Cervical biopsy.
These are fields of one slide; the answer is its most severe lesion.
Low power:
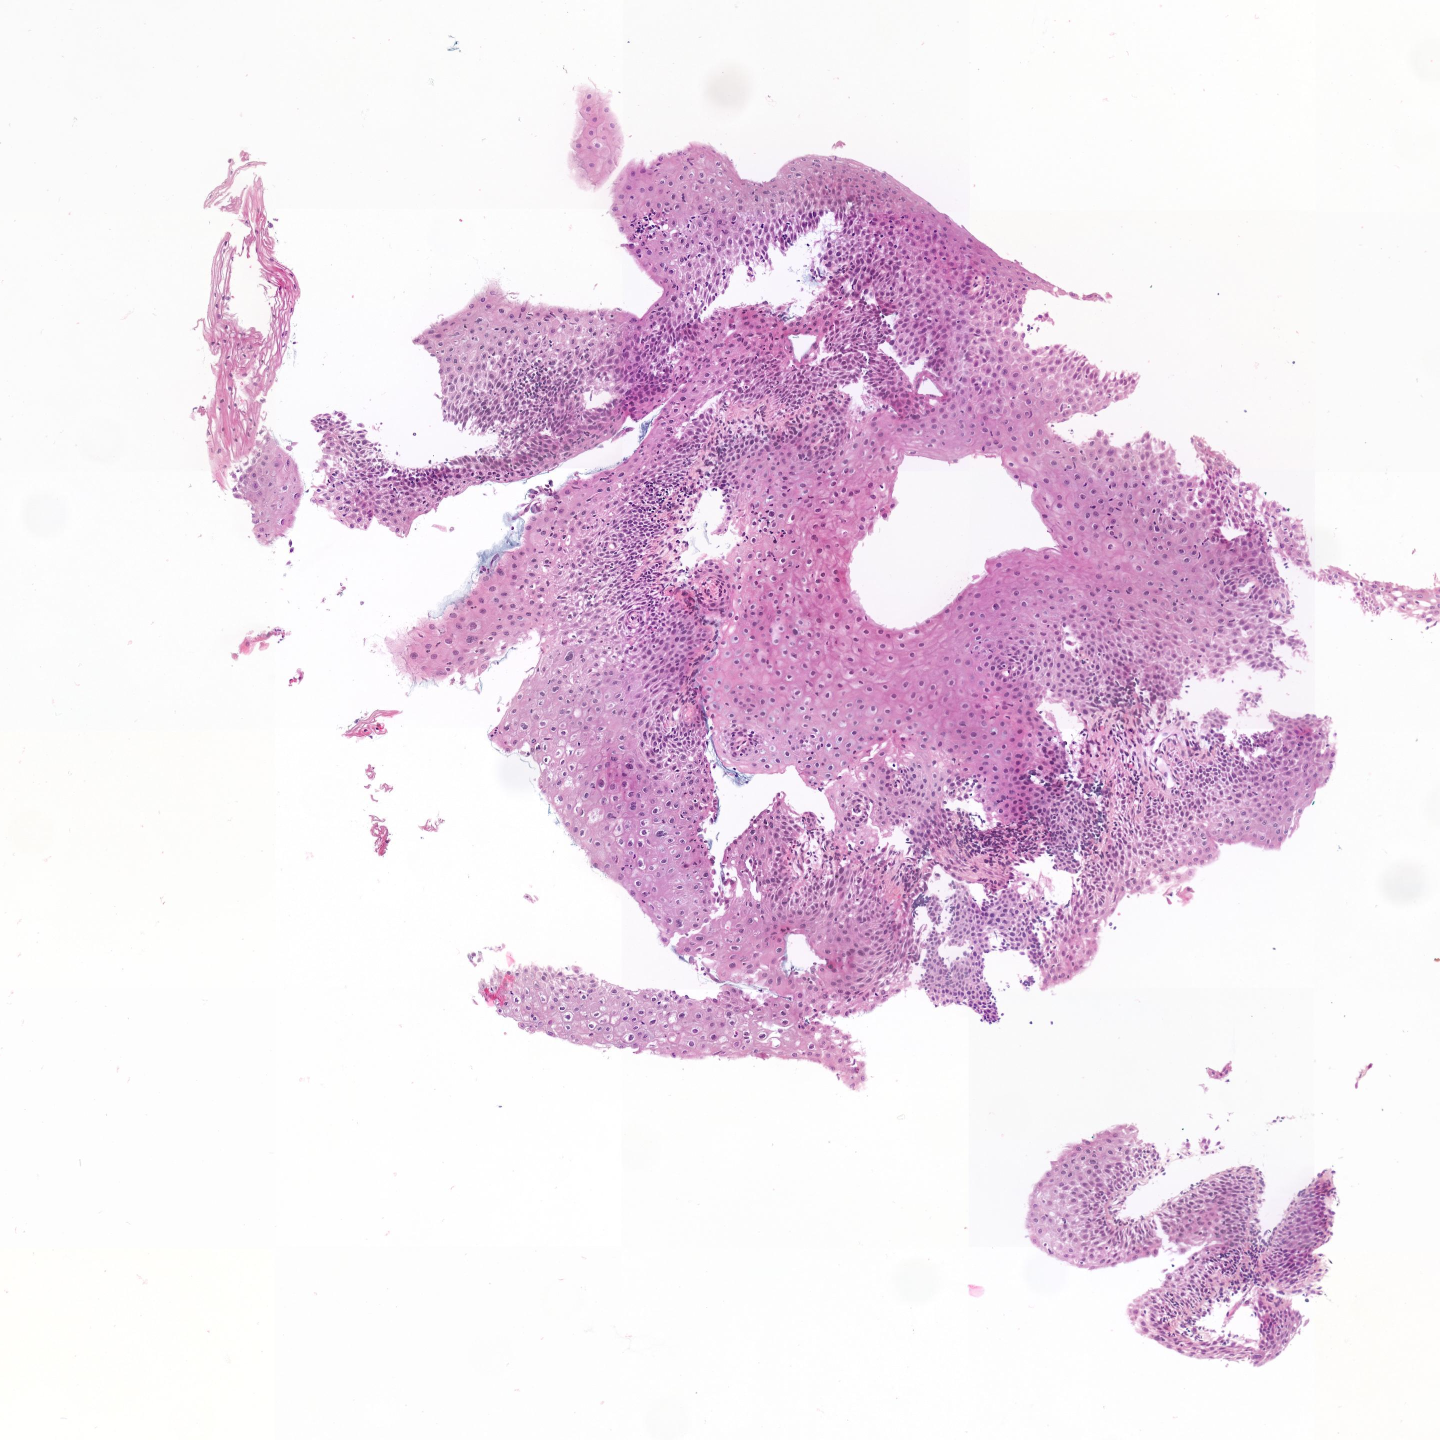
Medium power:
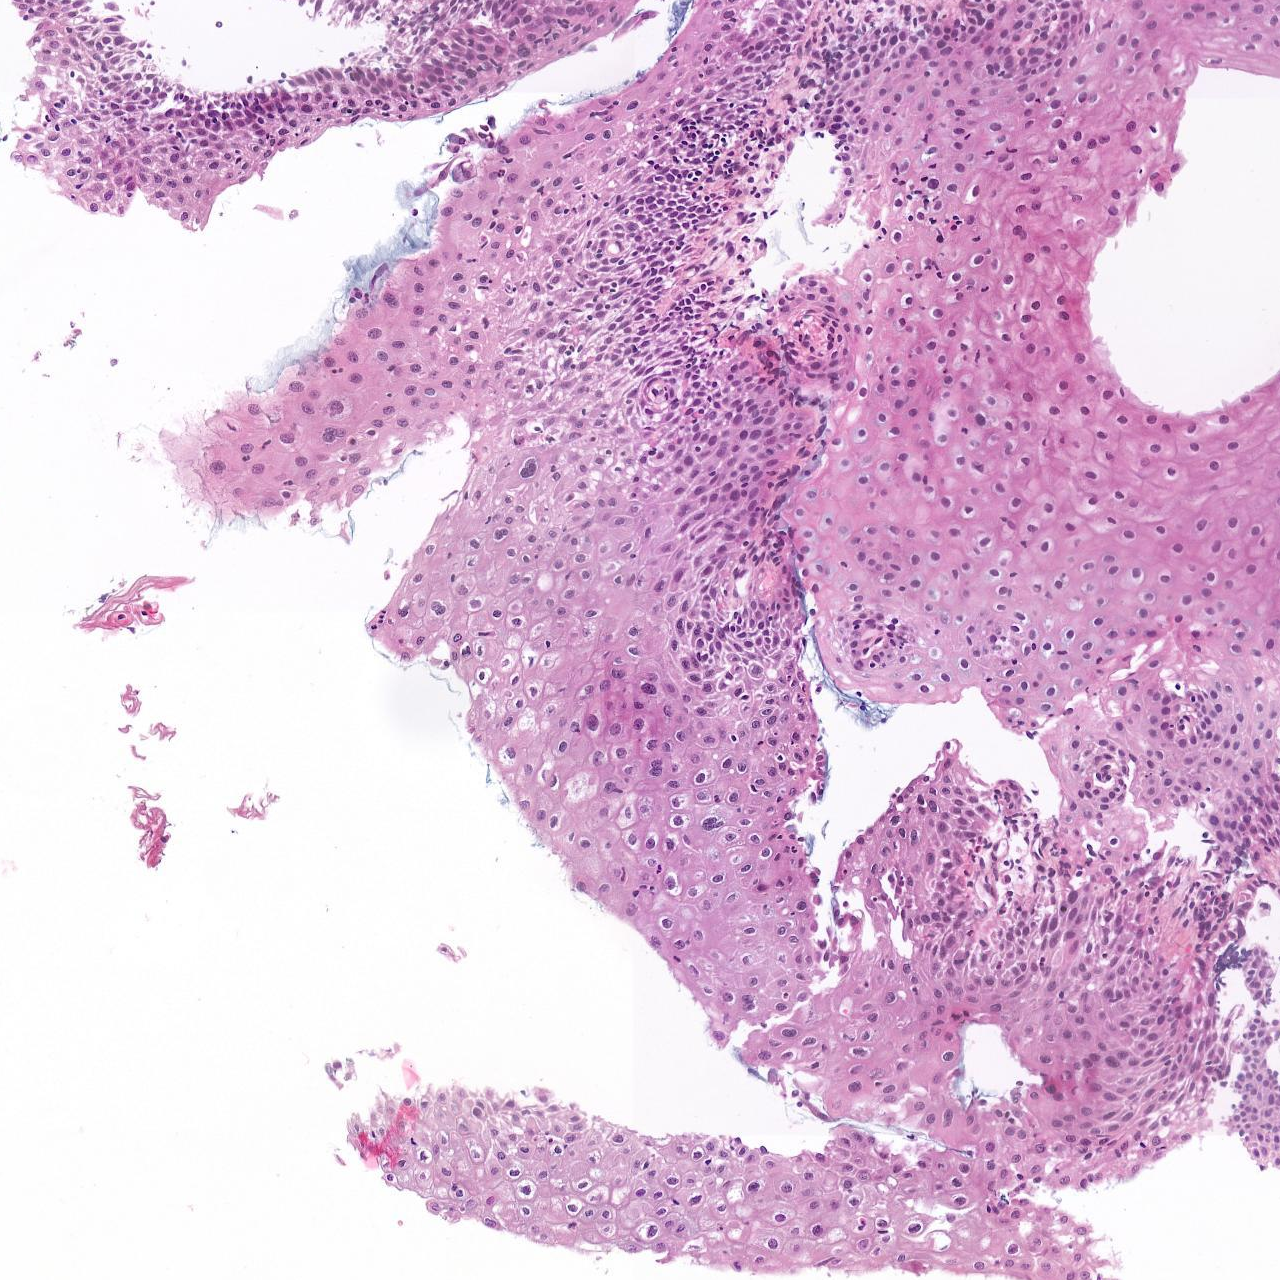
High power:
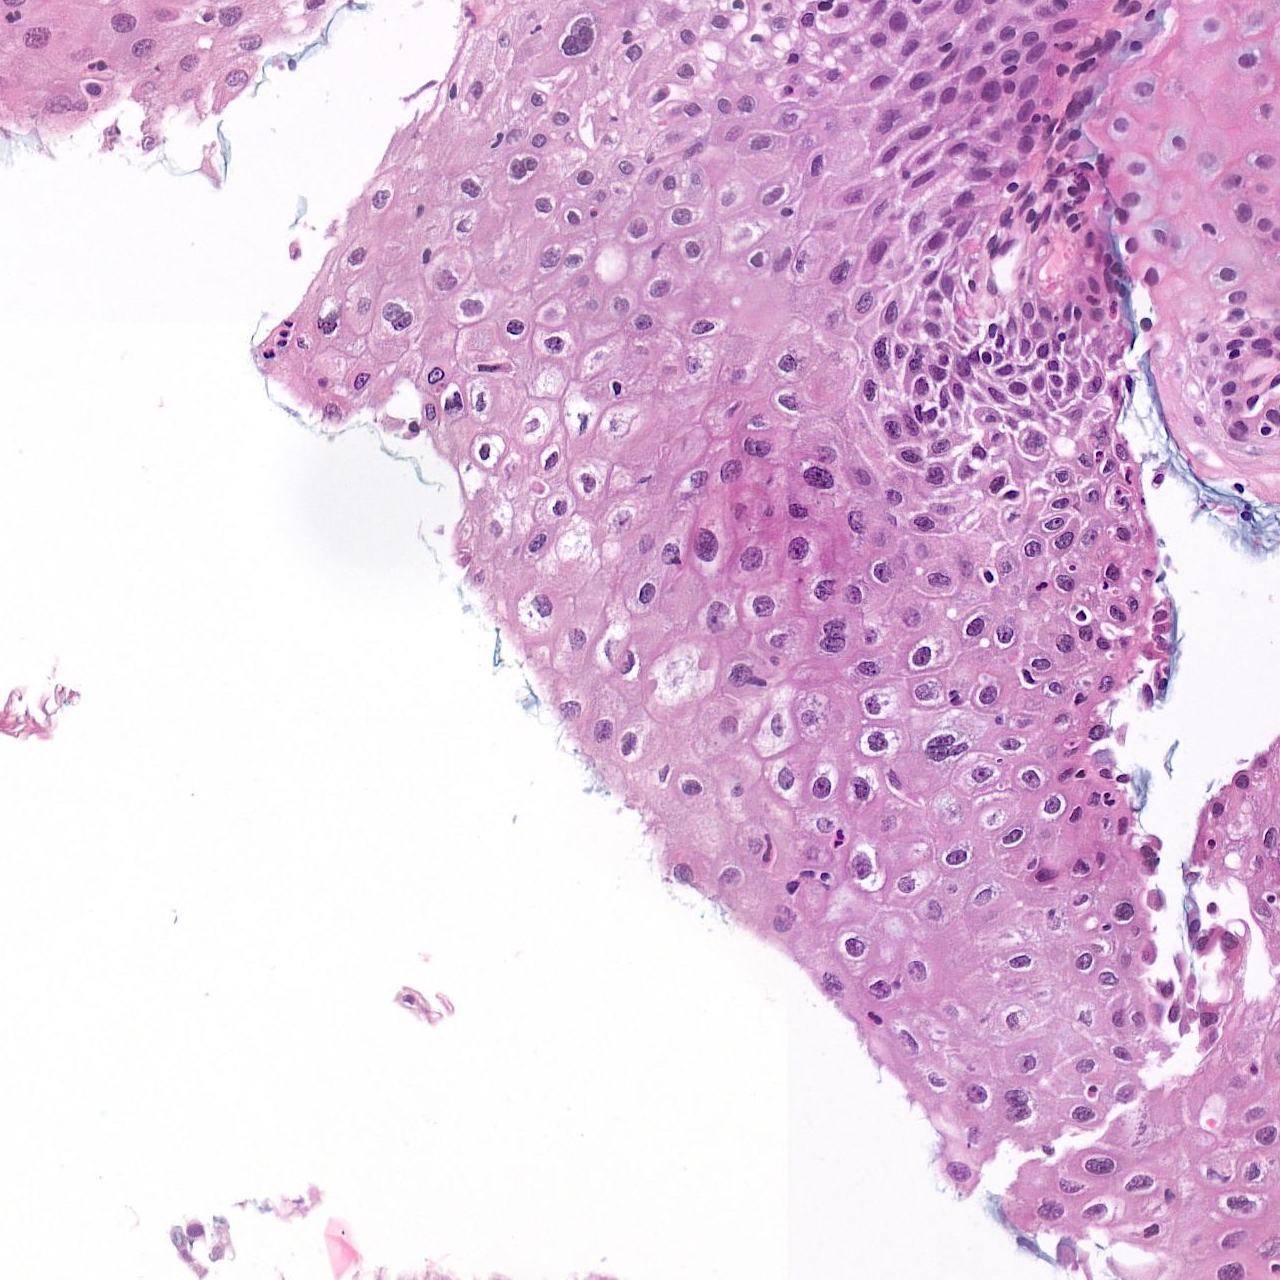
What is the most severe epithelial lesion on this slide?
Slide grade: low-grade squamous intraepithelial lesion.